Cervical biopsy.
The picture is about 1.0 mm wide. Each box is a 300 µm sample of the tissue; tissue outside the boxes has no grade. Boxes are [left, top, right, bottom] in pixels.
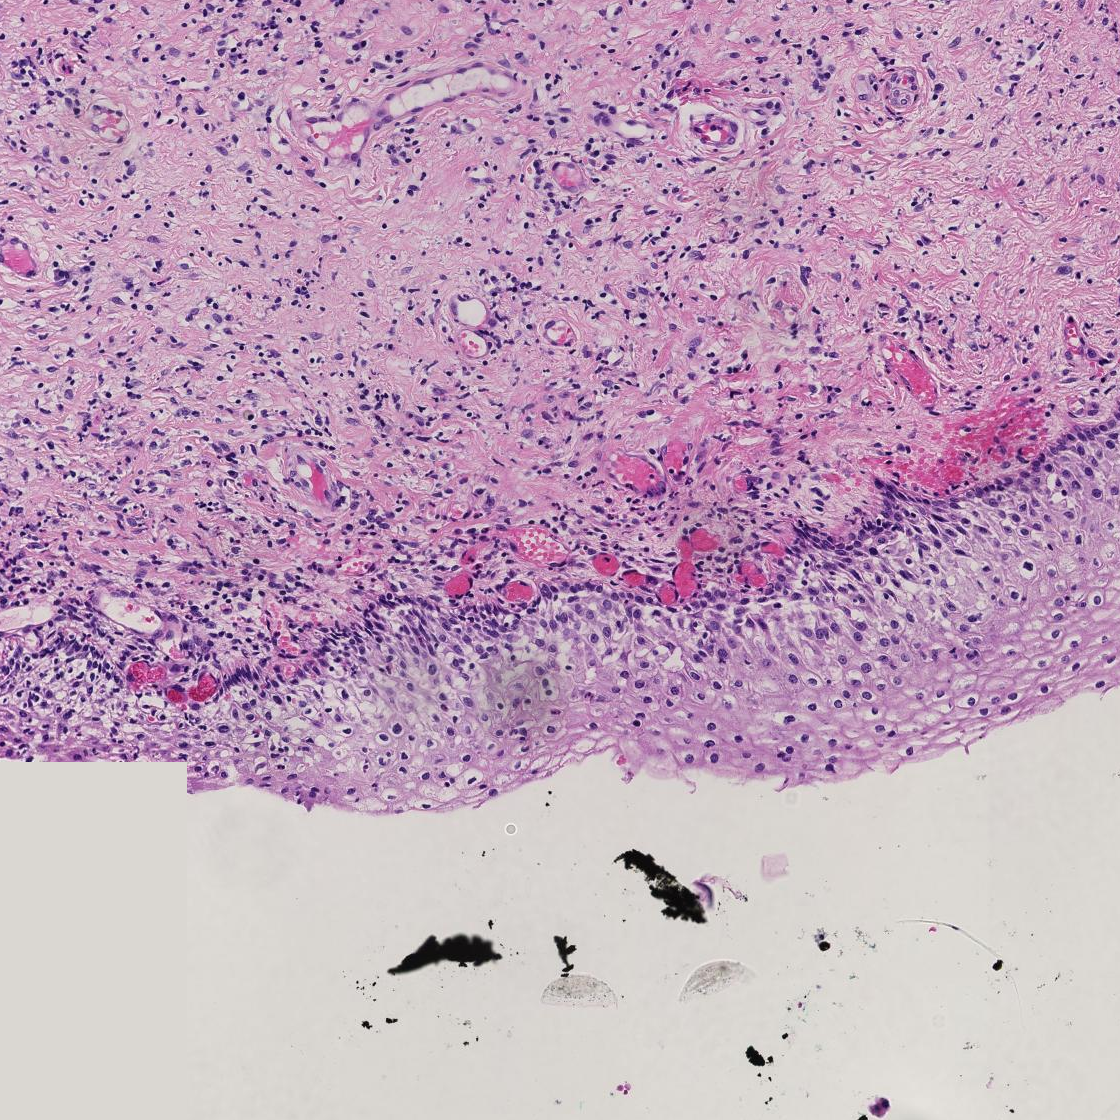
Benign (normal or subnormal): [509, 472, 841, 803]